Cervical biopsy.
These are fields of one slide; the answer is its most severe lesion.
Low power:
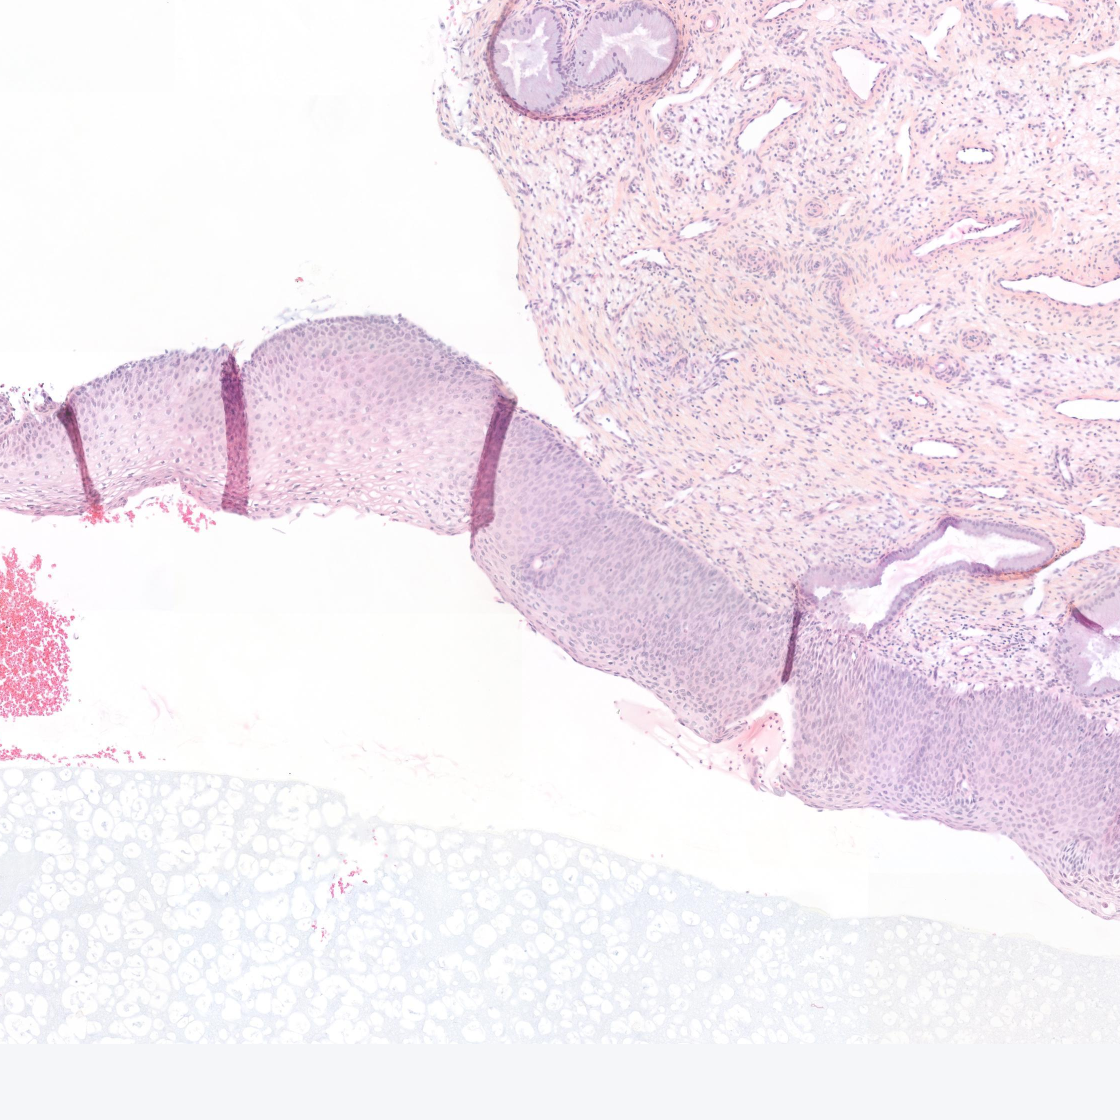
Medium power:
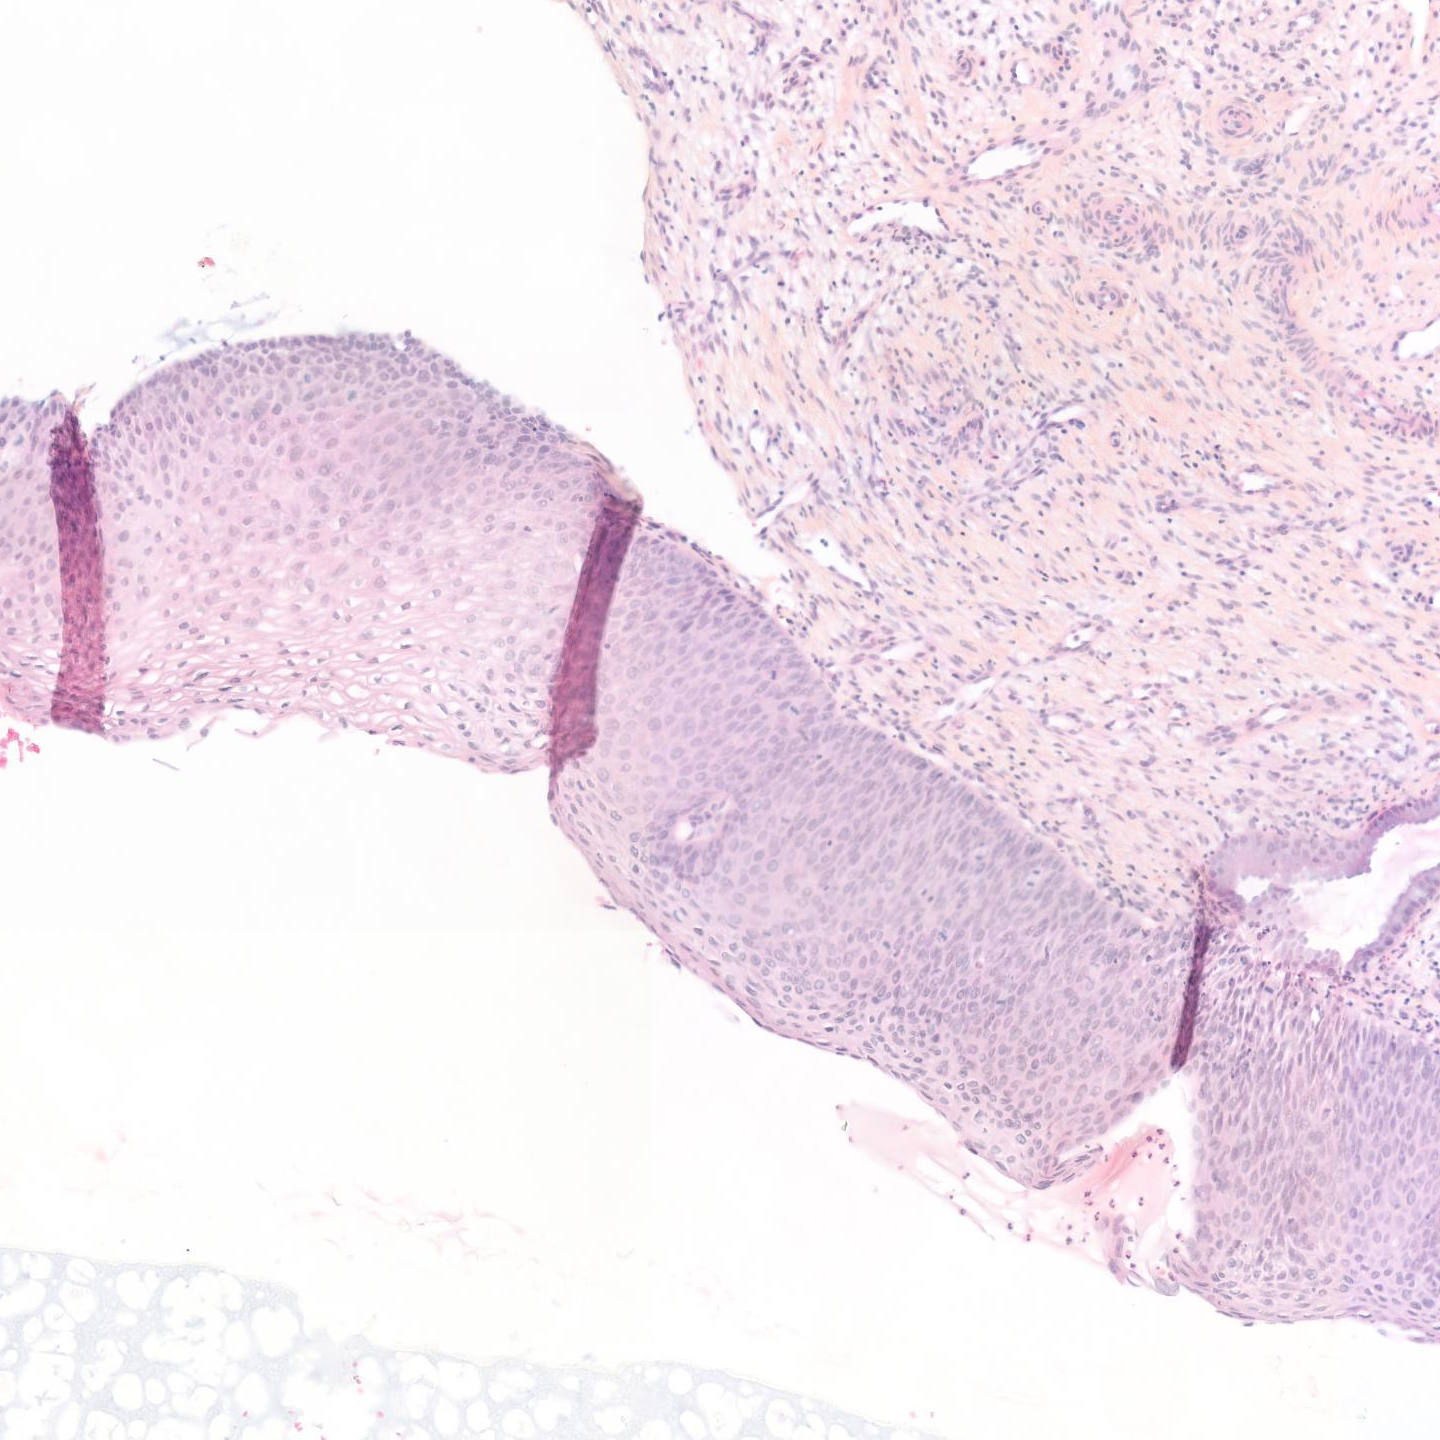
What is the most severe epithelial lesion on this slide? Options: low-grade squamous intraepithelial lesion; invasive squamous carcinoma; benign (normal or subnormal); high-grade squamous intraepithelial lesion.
High-grade squamous intraepithelial lesion.